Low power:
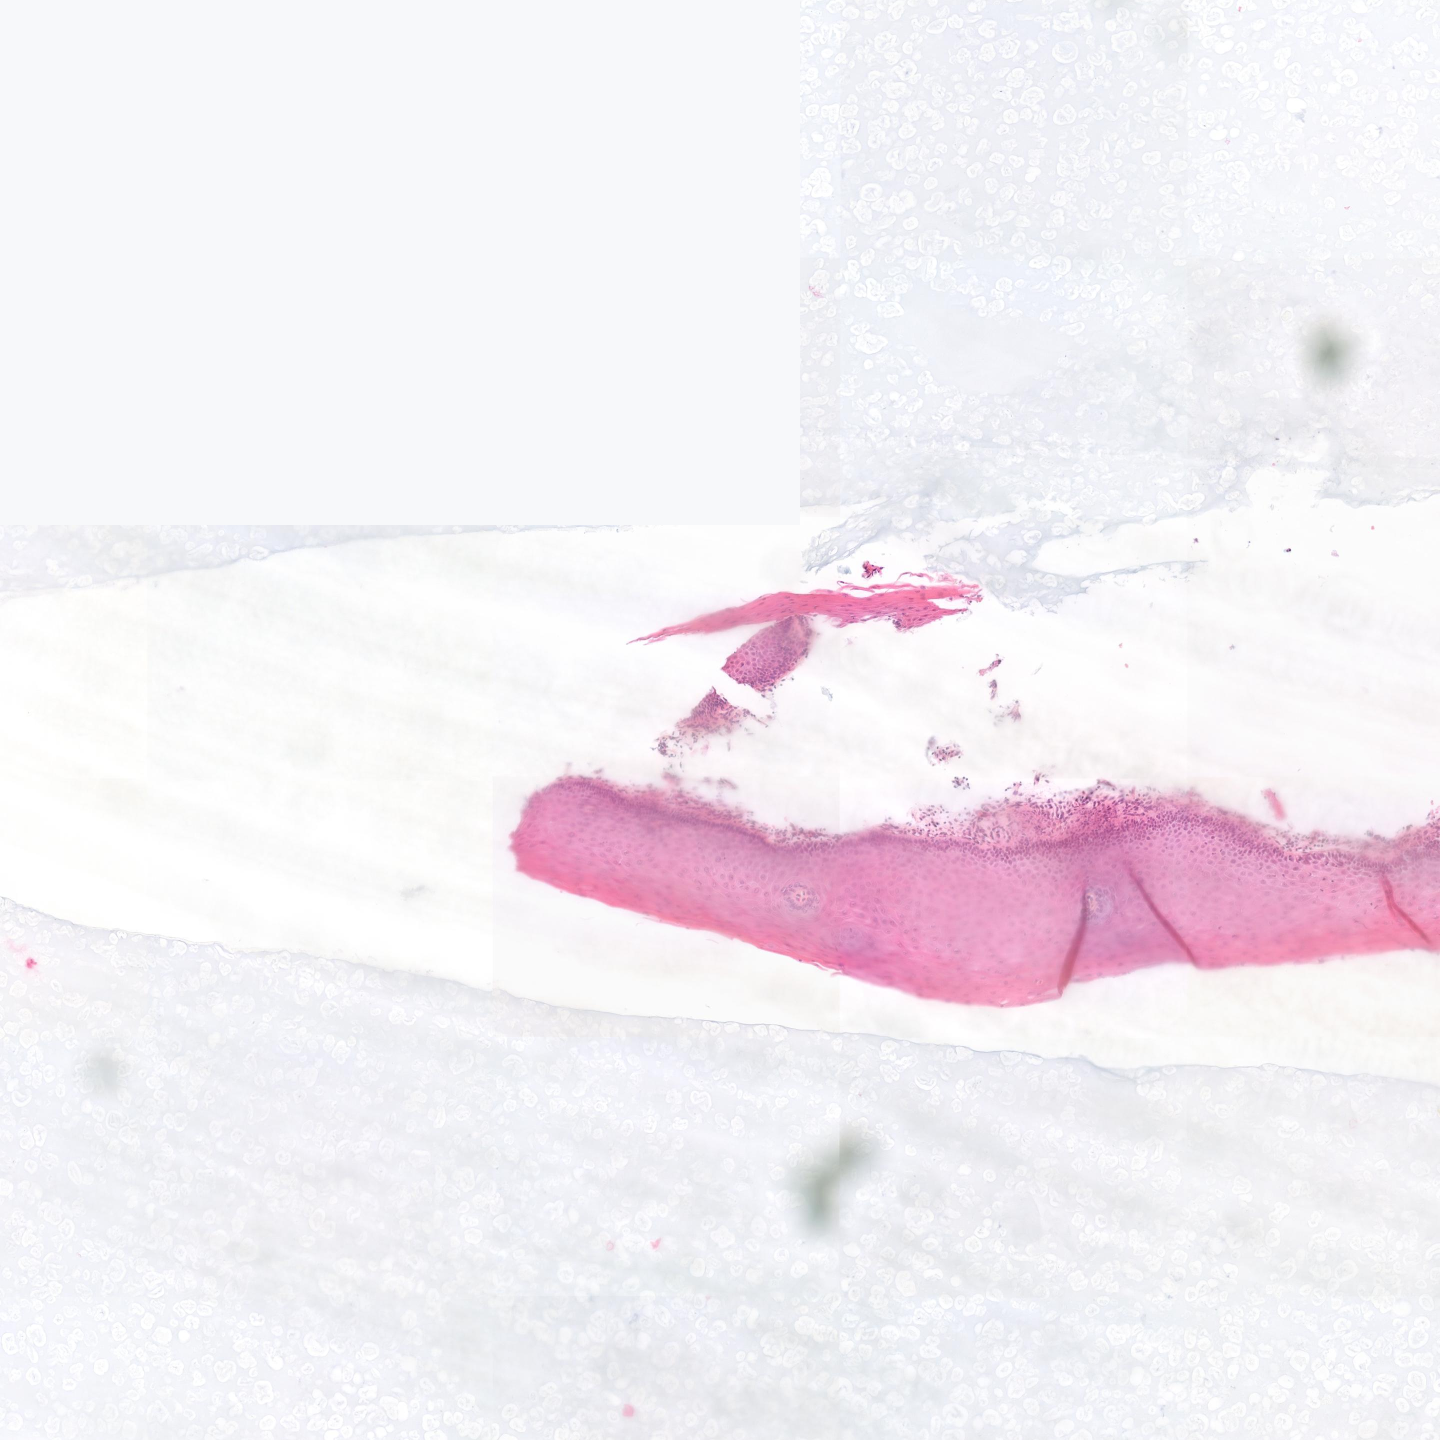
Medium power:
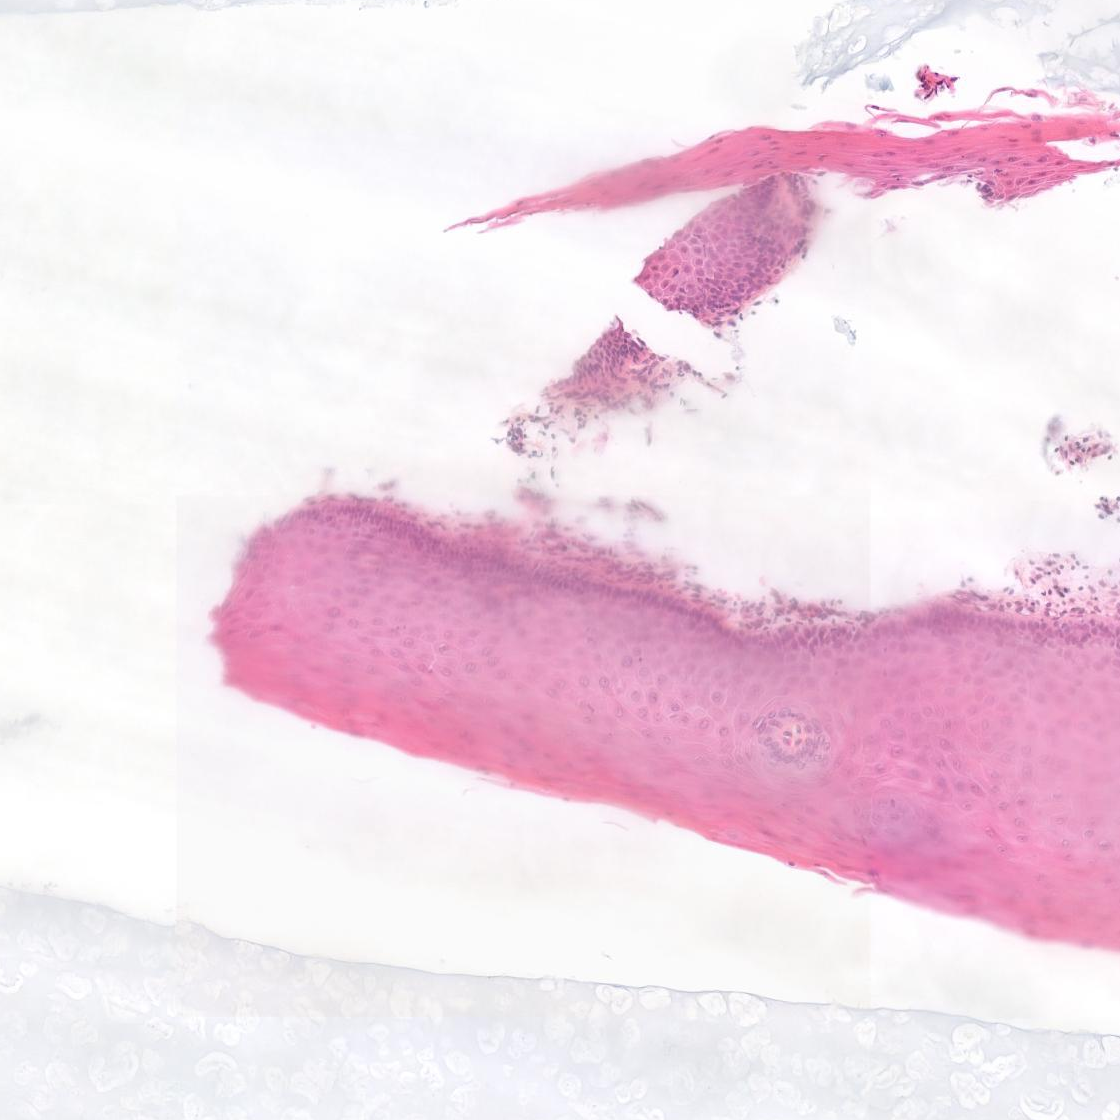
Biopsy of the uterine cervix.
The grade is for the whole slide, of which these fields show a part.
Slide grade: benign (normal or subnormal).